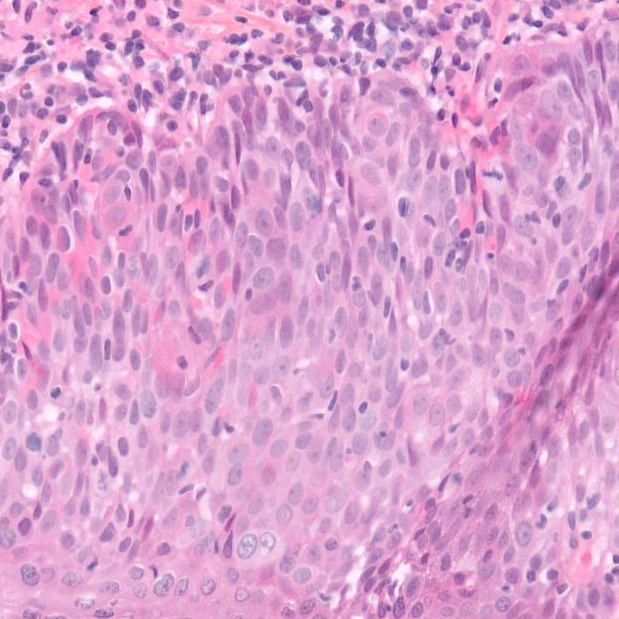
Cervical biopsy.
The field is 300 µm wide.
HSIL (high-grade squamous intraepithelial lesion).